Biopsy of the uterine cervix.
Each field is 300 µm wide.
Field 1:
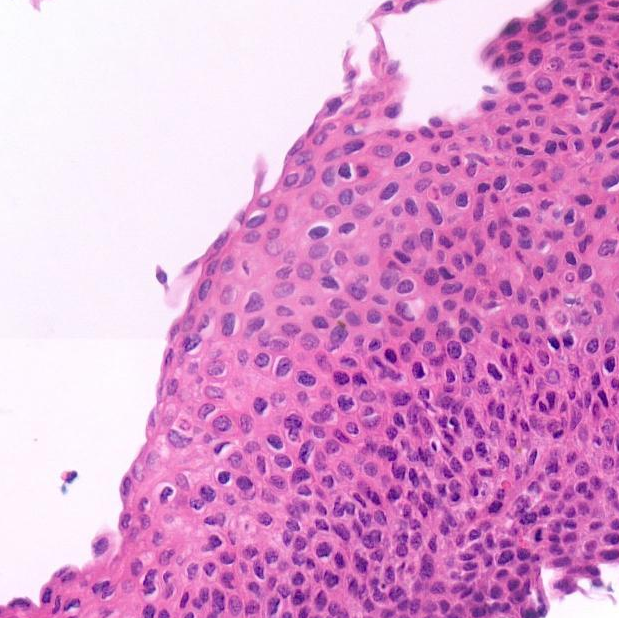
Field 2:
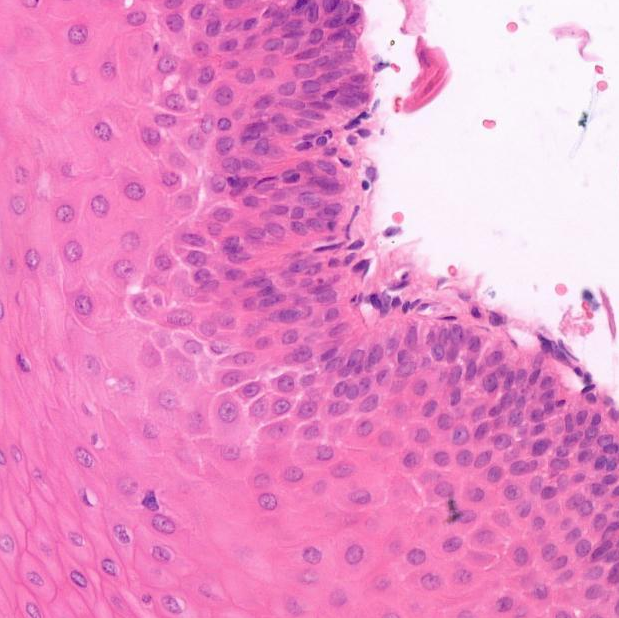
Field 1: HSIL (high-grade squamous intraepithelial lesion).
Field 2: benign.